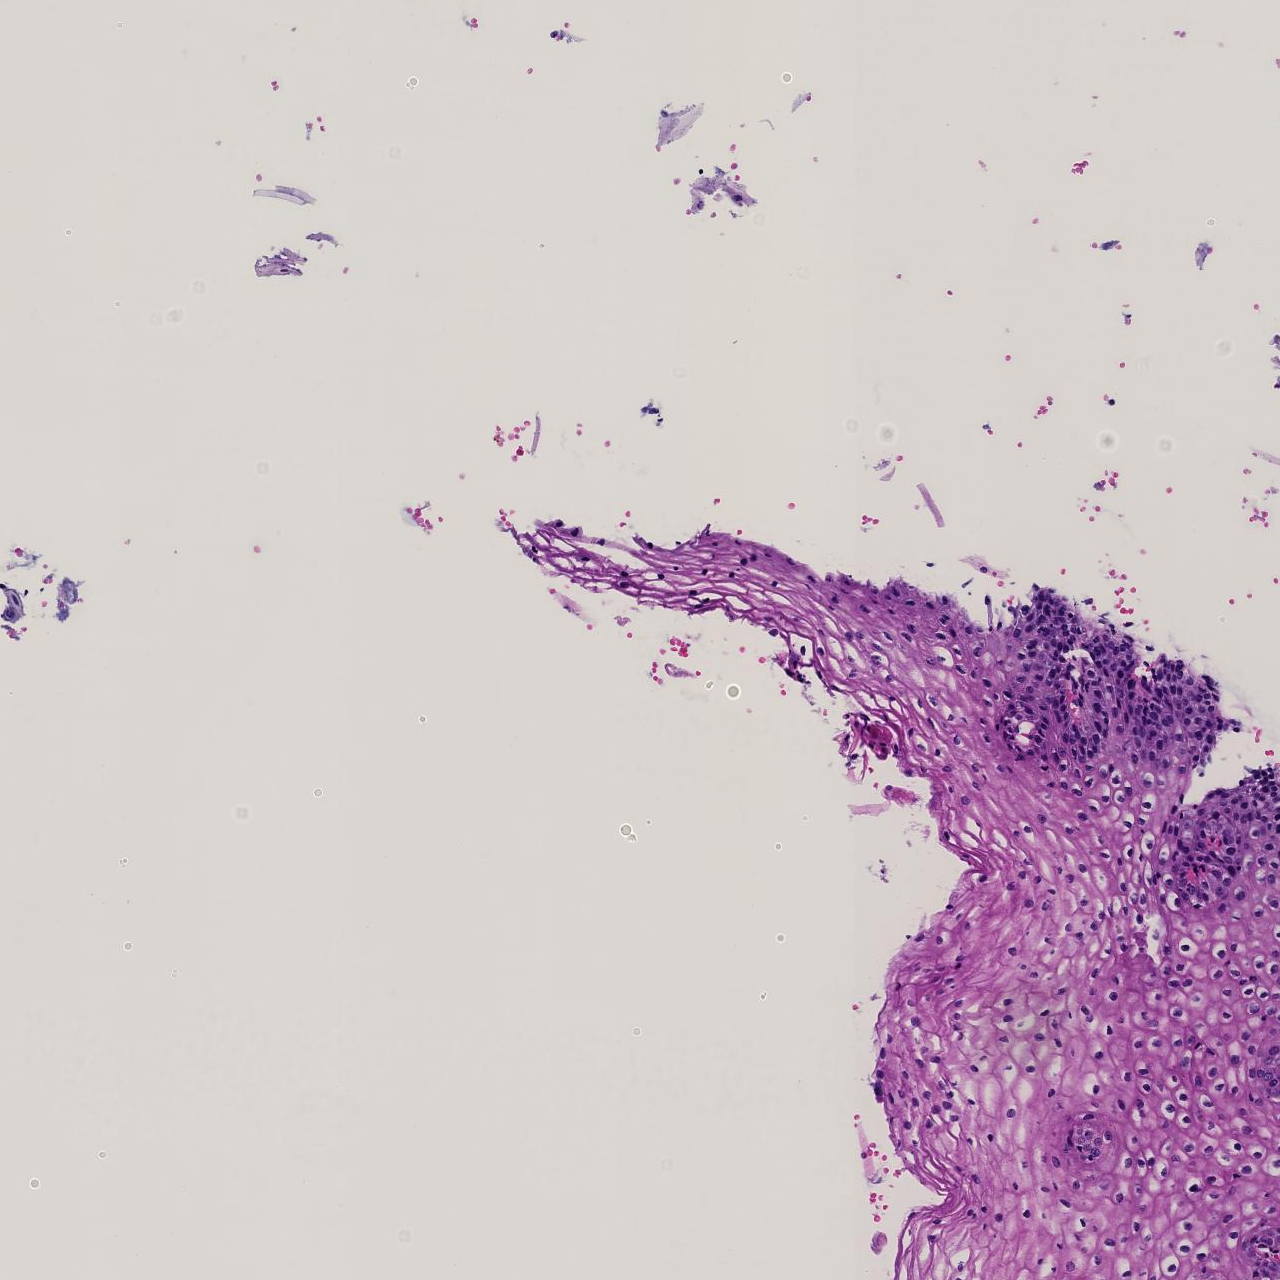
Biopsy of the uterine cervix.
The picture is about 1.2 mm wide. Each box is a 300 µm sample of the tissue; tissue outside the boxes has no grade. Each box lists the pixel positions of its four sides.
LSIL (low-grade squamous intraepithelial lesion): left=727, top=498, right=1058, bottom=830; left=935, top=716, right=1266, bottom=1048